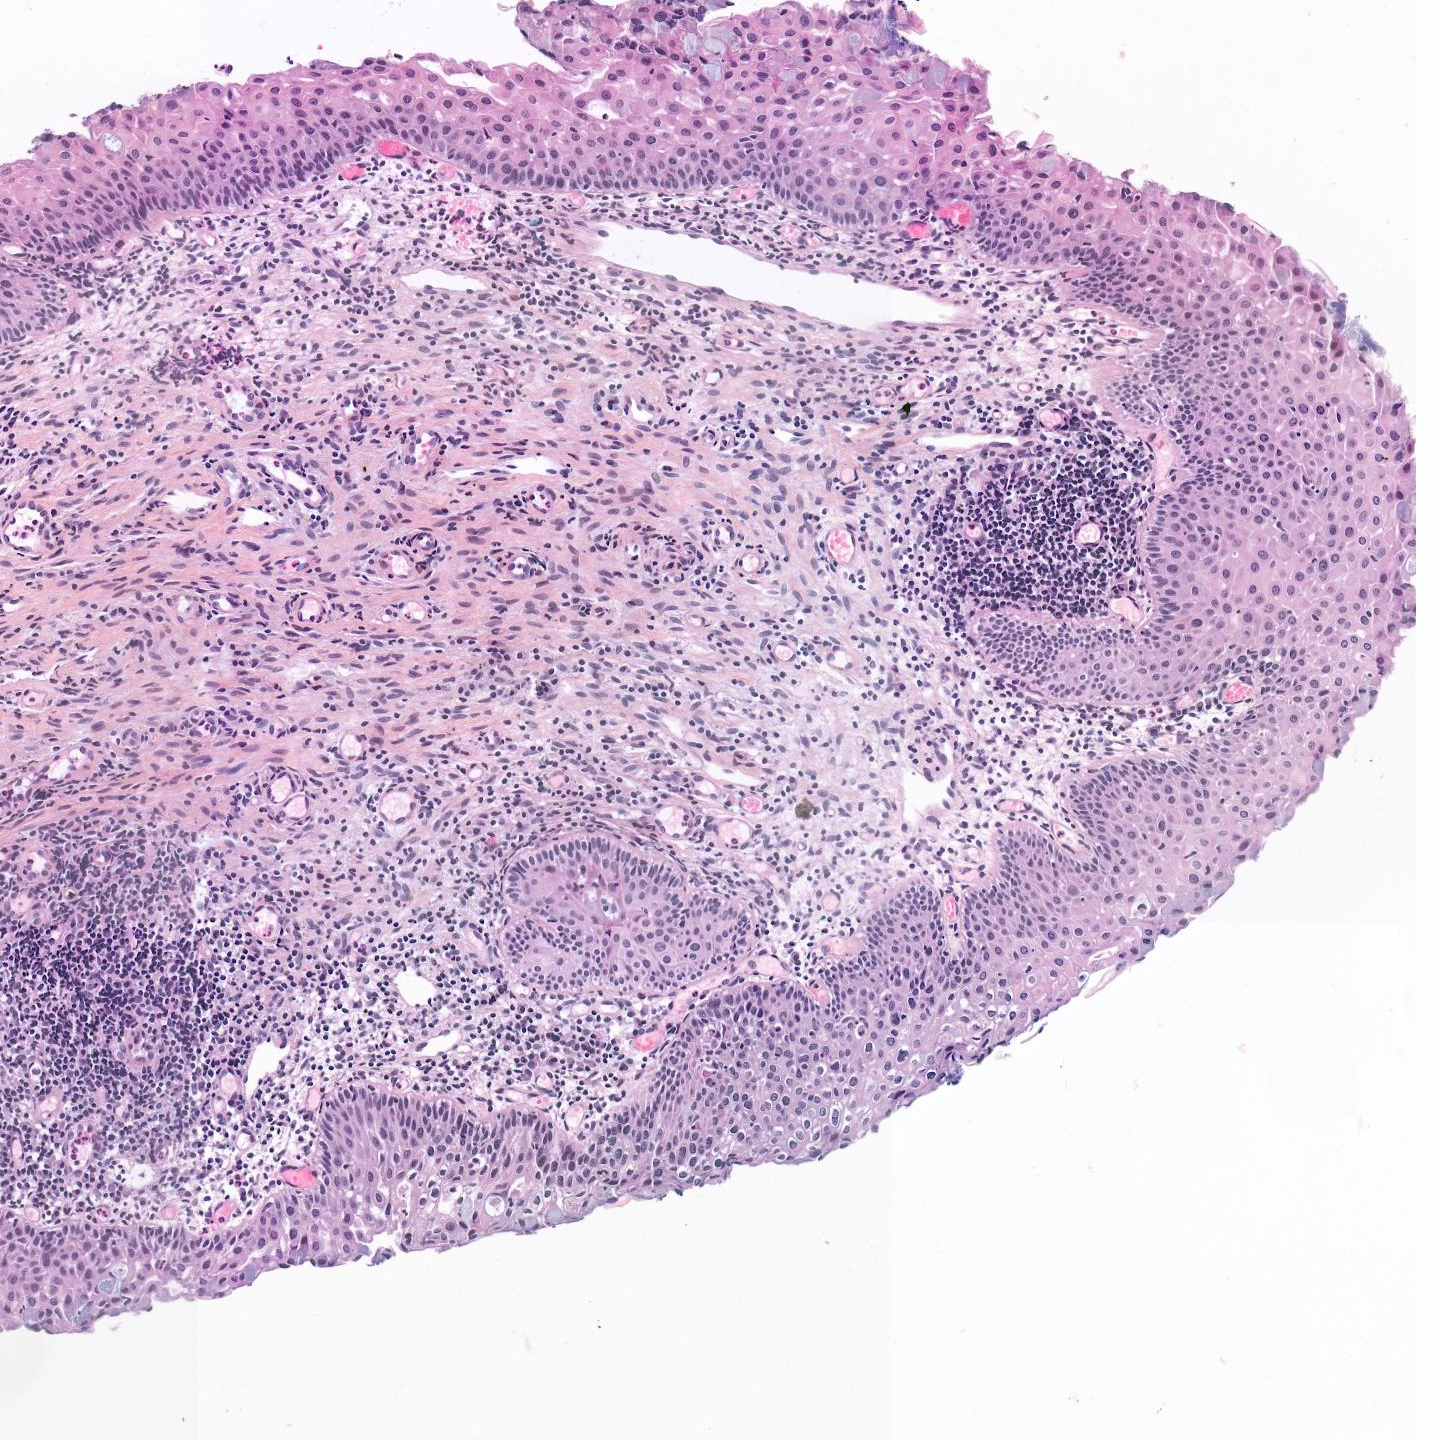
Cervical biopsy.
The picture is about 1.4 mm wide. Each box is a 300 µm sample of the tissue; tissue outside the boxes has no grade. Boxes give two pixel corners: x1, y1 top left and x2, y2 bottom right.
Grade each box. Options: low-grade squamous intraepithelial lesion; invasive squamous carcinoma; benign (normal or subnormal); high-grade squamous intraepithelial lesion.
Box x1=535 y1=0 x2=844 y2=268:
Benign (normal or subnormal).
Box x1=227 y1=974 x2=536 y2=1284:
Benign (normal or subnormal).
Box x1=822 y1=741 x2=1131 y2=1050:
Benign (normal or subnormal).
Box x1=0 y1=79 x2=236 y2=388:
Benign (normal or subnormal).